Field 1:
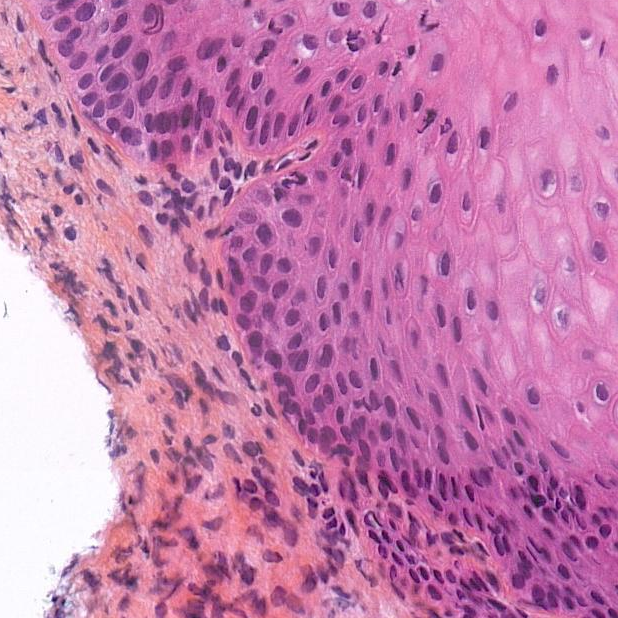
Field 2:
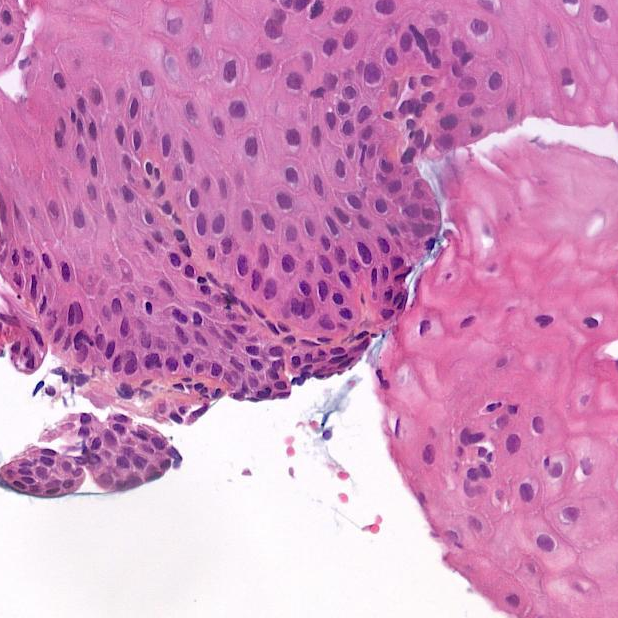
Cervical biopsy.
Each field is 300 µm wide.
Field 1: benign.
Field 2: benign.